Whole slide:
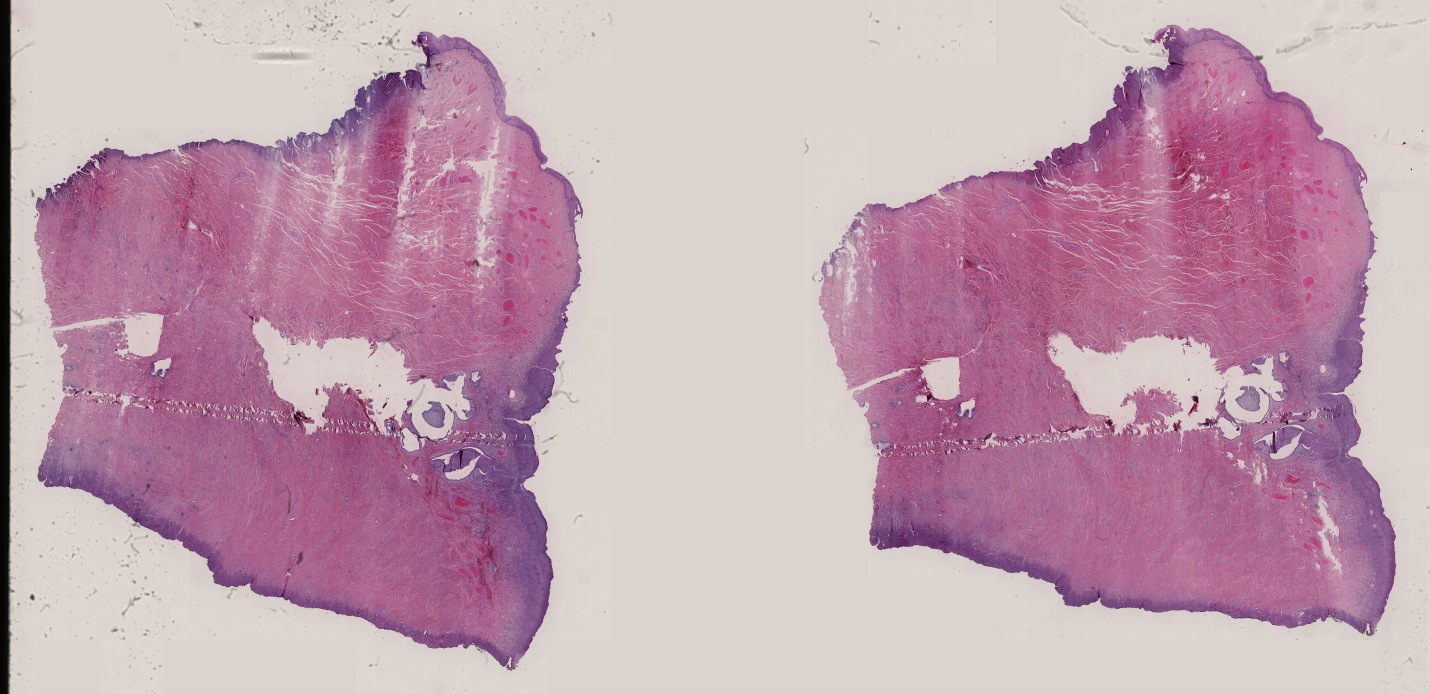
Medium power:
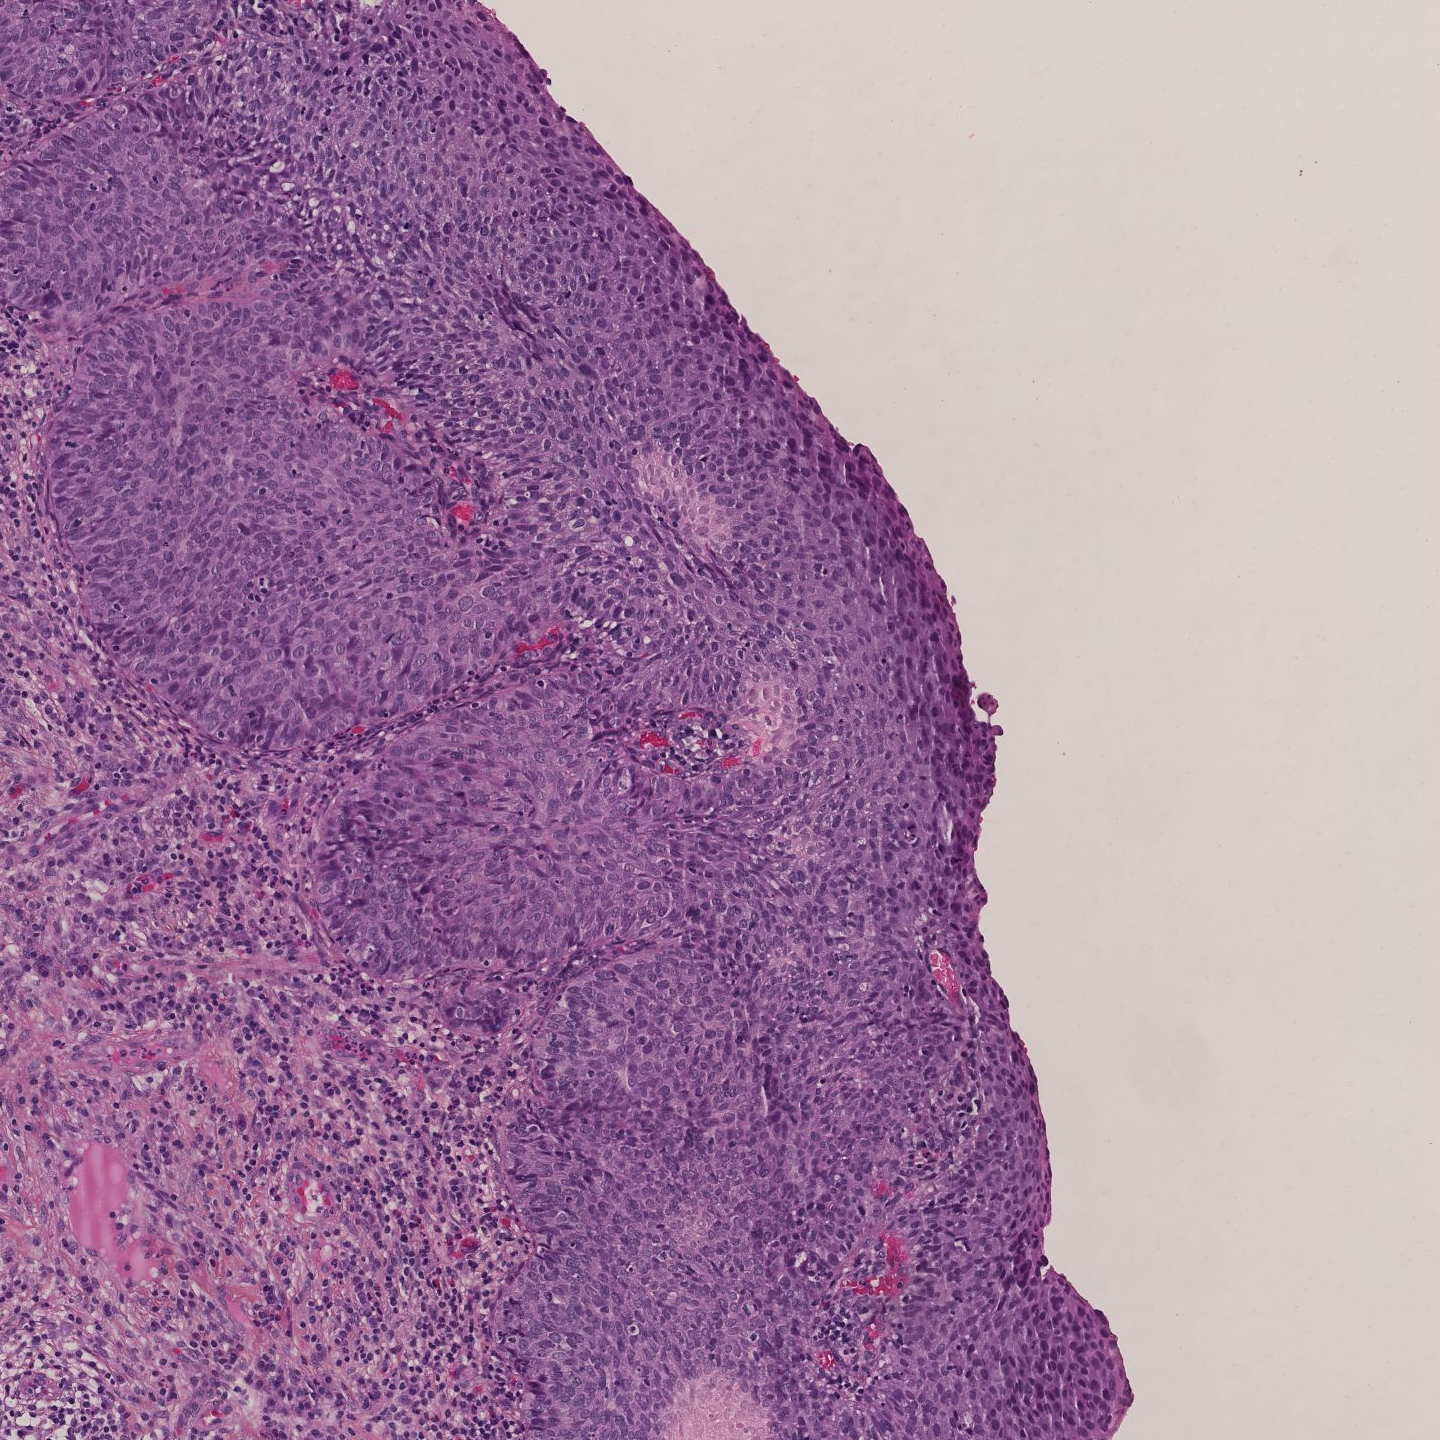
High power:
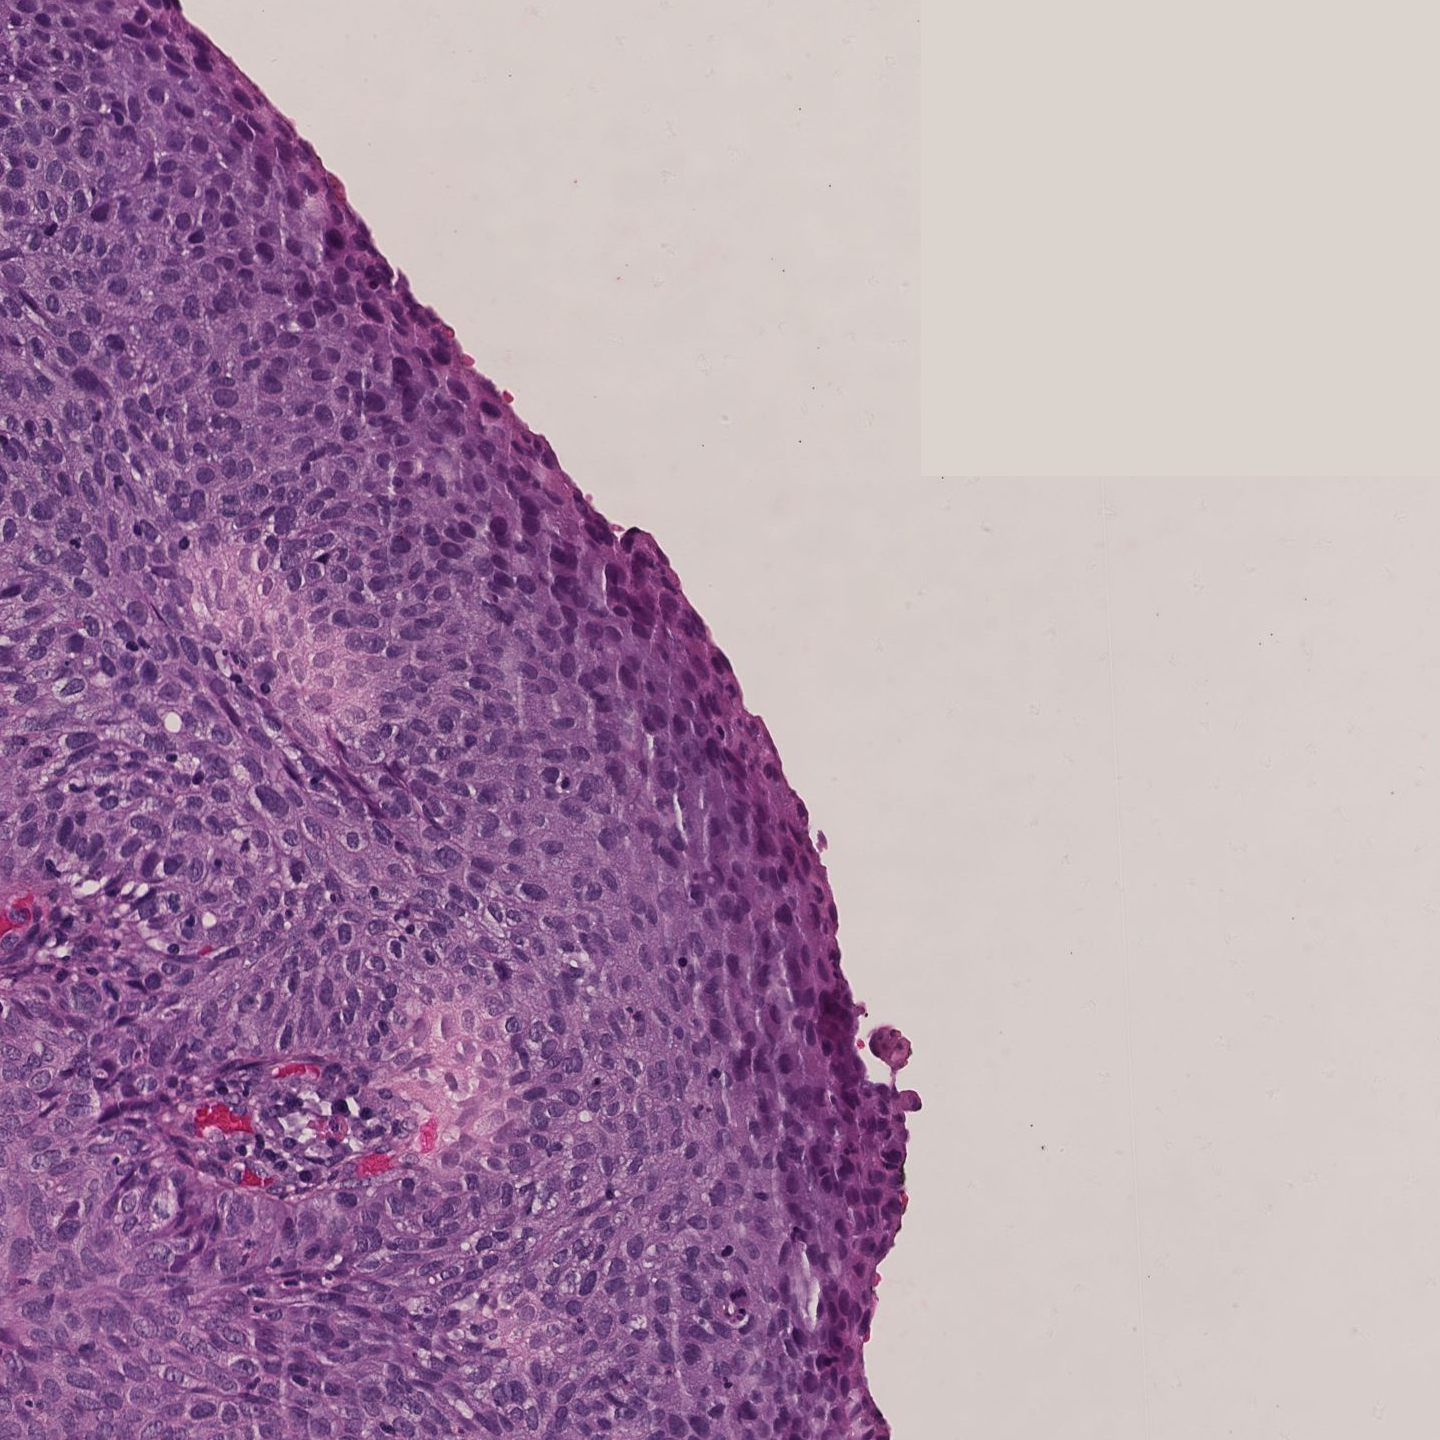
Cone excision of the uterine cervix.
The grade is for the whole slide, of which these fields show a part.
Slide grade: HSIL (high-grade squamous intraepithelial lesion).